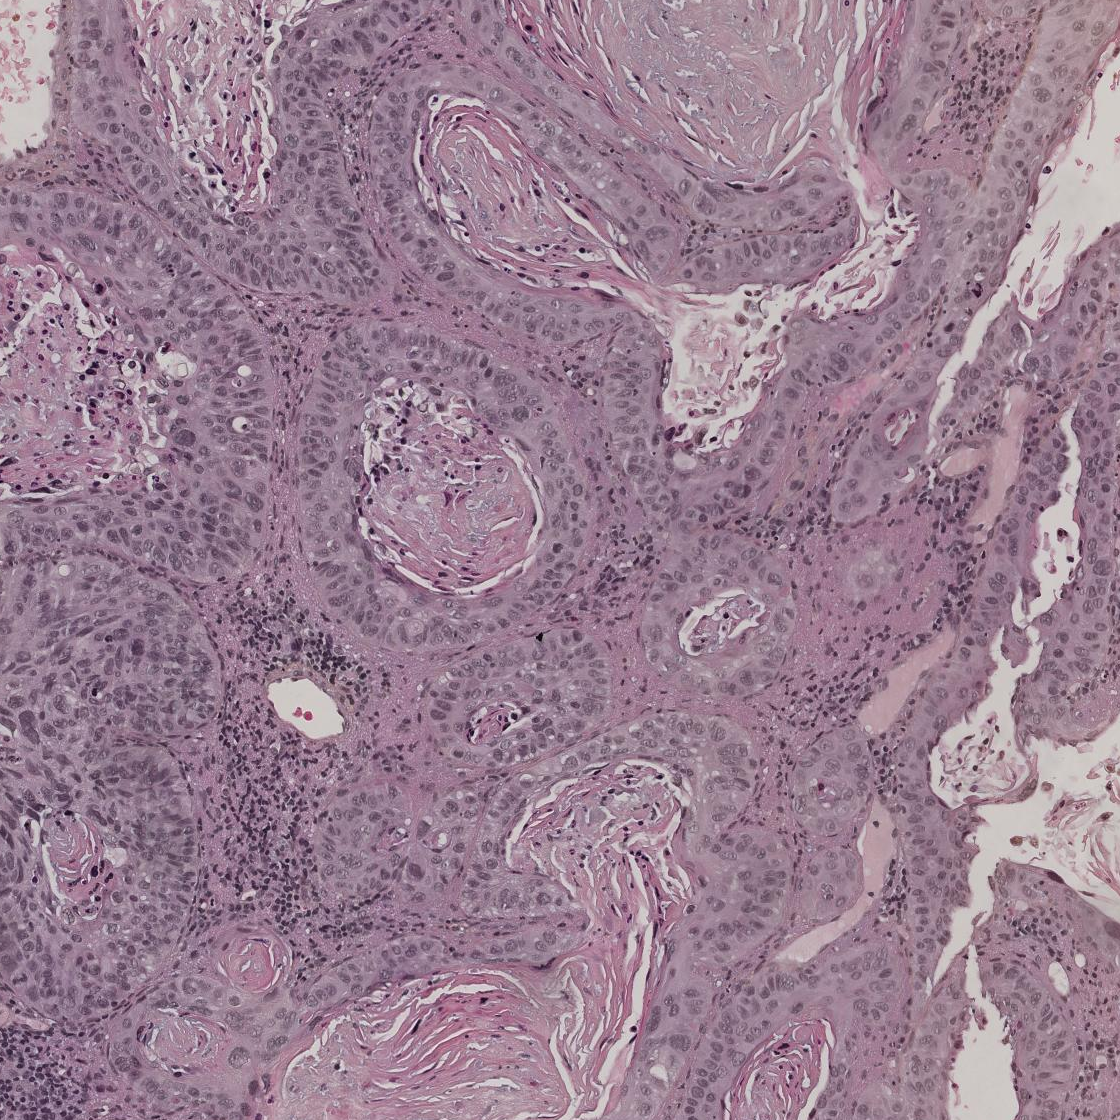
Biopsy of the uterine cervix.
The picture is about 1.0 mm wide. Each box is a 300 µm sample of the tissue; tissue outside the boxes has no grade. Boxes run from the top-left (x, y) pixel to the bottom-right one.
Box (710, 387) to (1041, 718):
Invasive squamous carcinoma.
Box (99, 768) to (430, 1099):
Invasive squamous carcinoma.